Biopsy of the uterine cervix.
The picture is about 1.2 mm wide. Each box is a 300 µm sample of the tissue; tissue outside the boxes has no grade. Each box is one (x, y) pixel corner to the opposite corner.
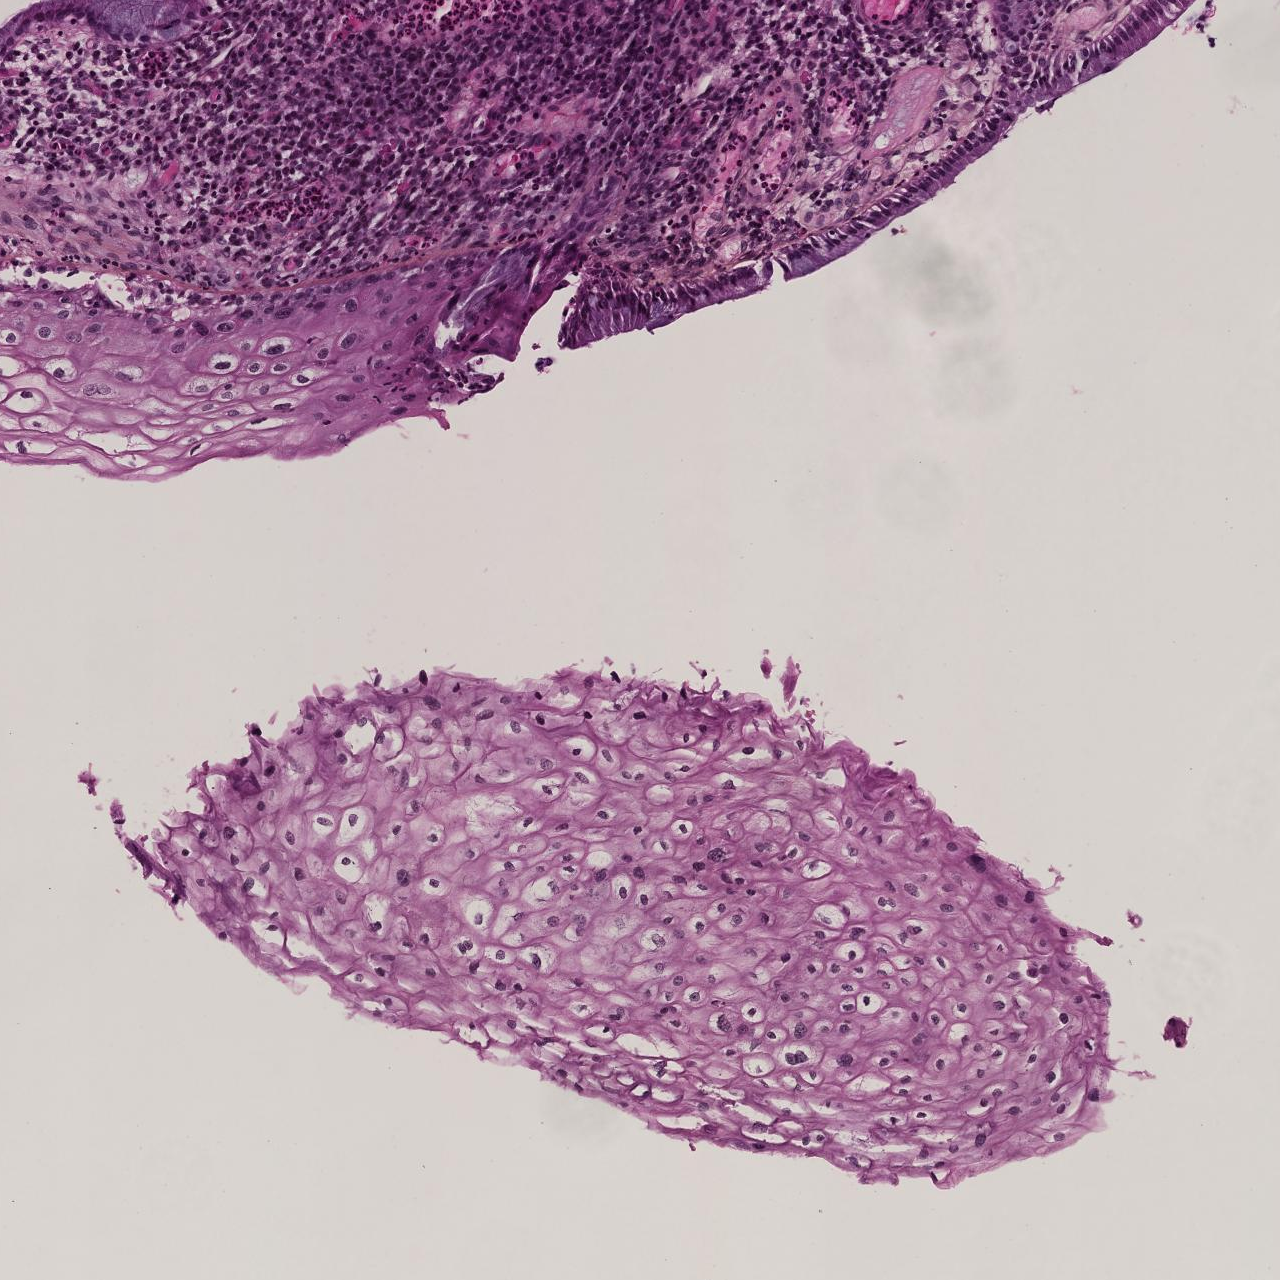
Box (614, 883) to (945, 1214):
Low-grade squamous intraepithelial lesion.
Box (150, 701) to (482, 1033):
Low-grade squamous intraepithelial lesion.
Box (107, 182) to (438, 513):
Low-grade squamous intraepithelial lesion.